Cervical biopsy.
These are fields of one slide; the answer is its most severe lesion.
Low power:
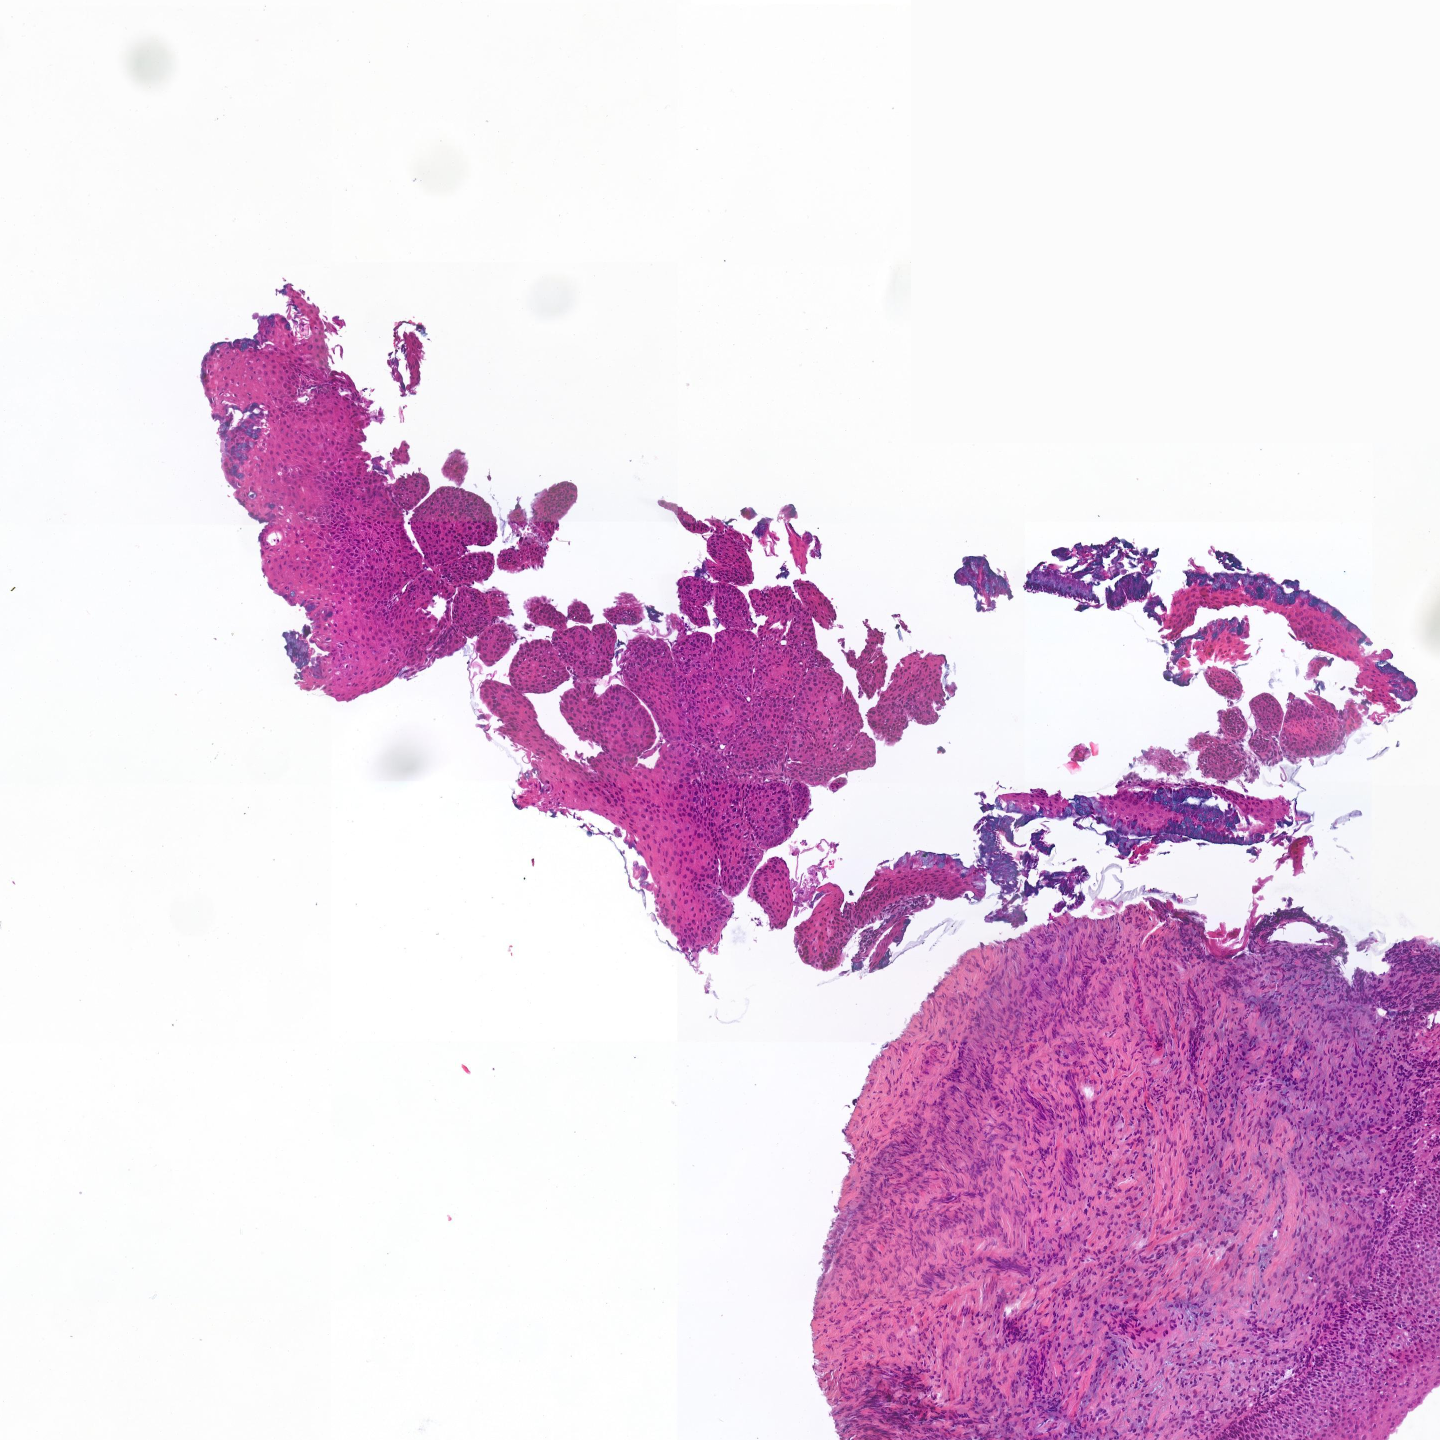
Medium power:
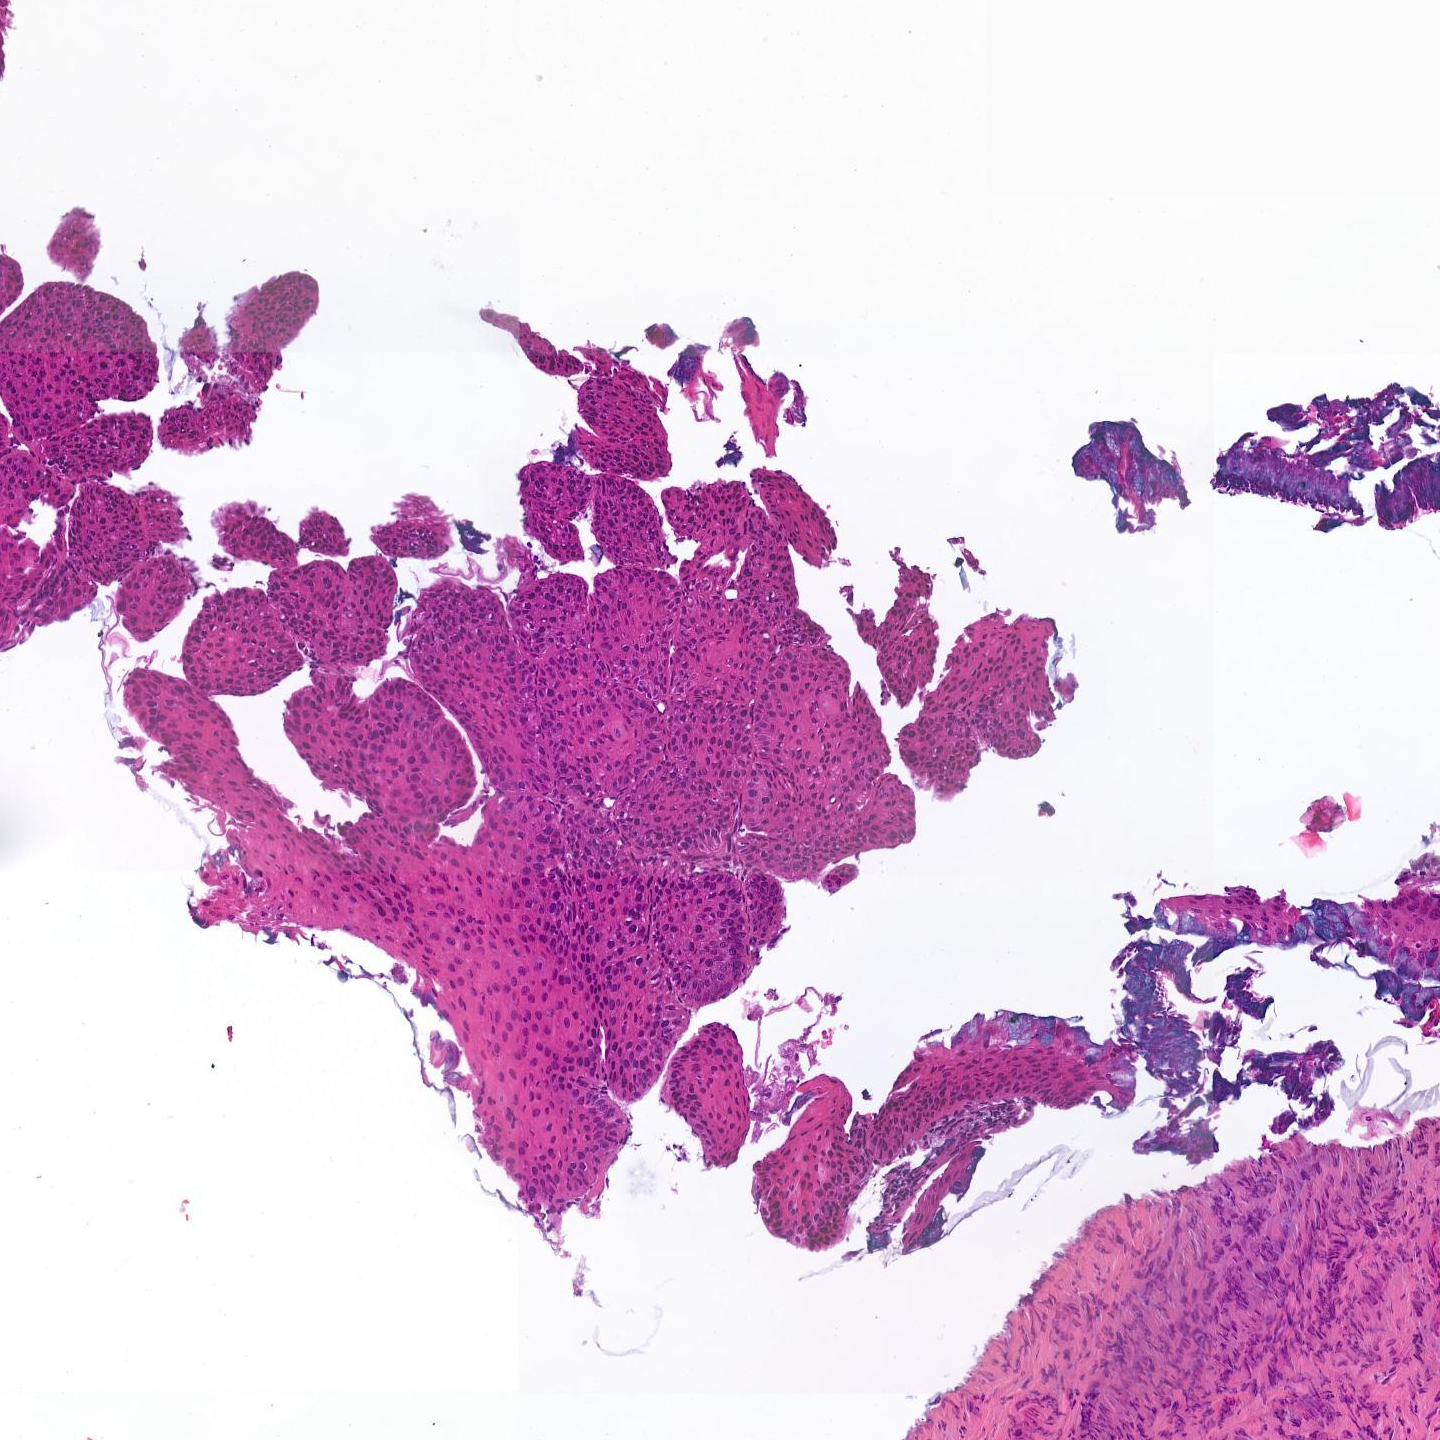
Slide grade: high-grade squamous intraepithelial lesion.